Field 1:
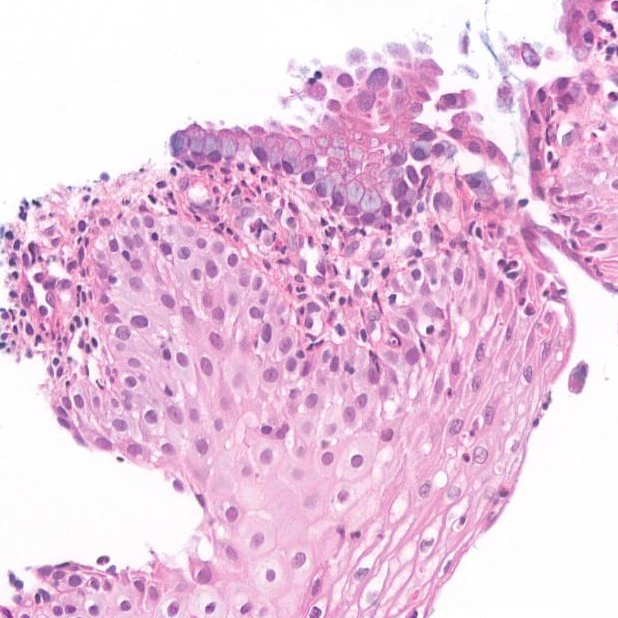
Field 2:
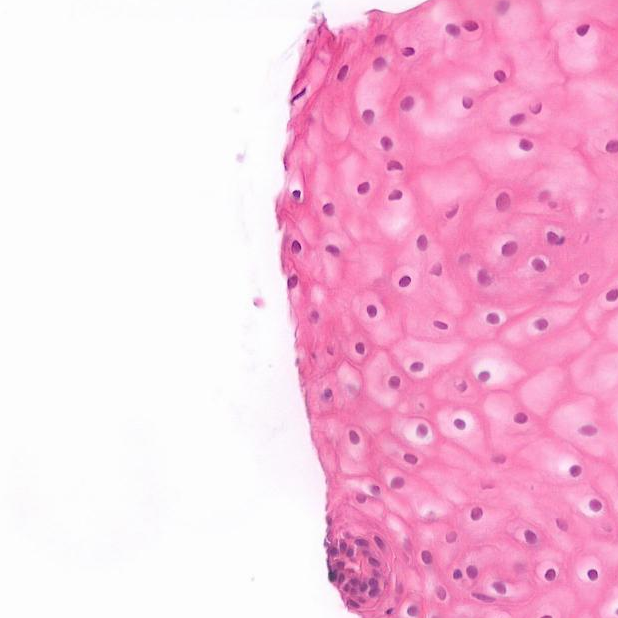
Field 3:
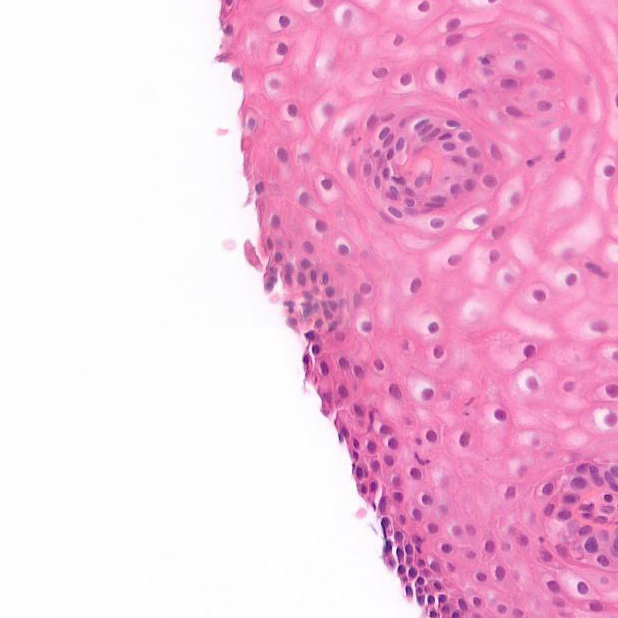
Cervical biopsy.
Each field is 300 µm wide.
Field 1: benign (normal or subnormal).
Field 2: benign (normal or subnormal).
Field 3: benign (normal or subnormal).